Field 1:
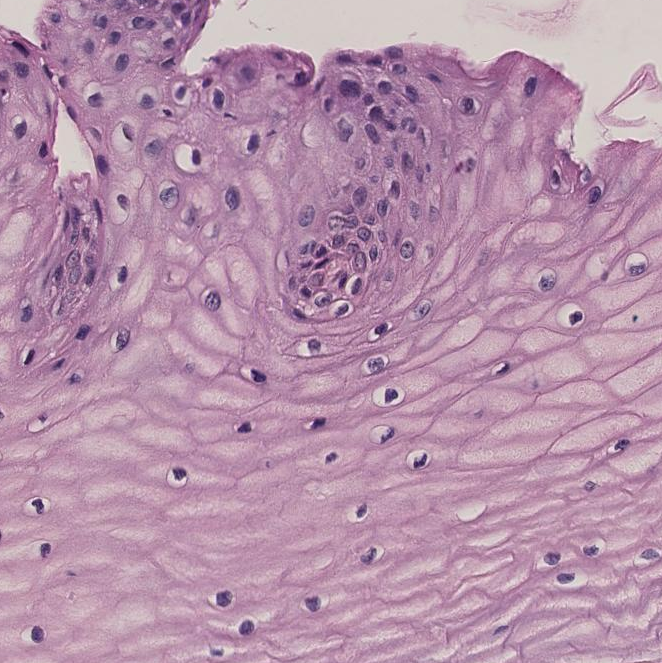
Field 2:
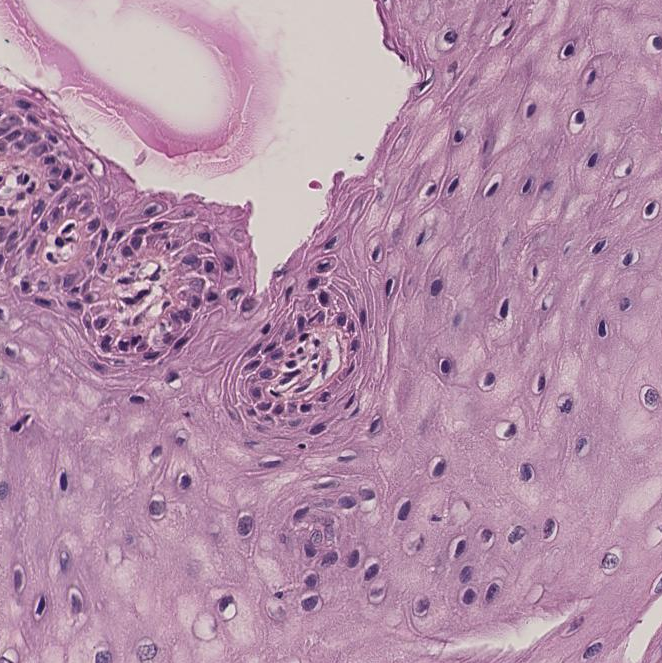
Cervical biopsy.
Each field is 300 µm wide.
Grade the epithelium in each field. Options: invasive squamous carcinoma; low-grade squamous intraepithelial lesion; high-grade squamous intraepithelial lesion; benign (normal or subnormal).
Field 1: benign (normal or subnormal).
Field 2: benign (normal or subnormal).